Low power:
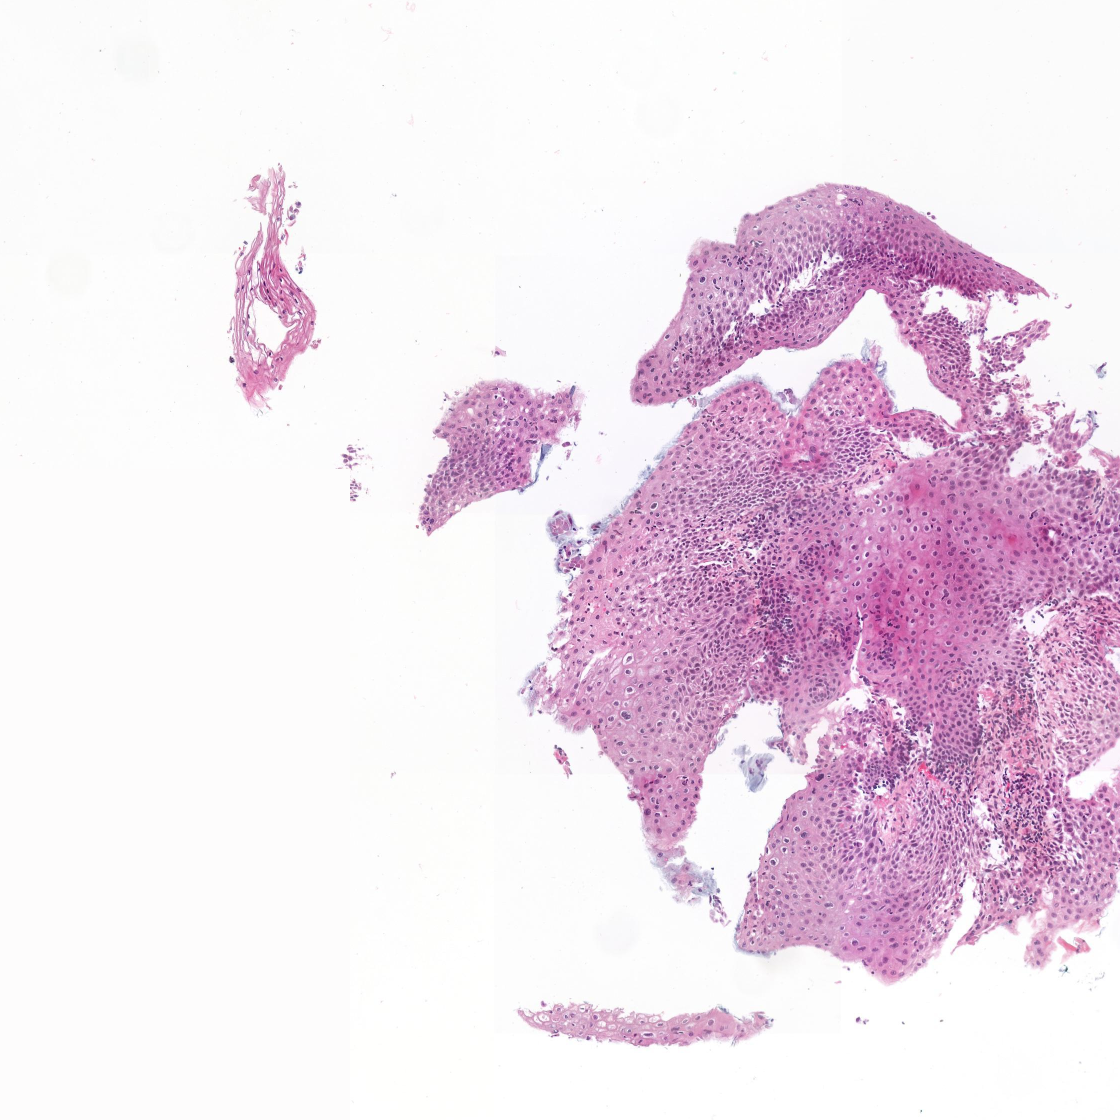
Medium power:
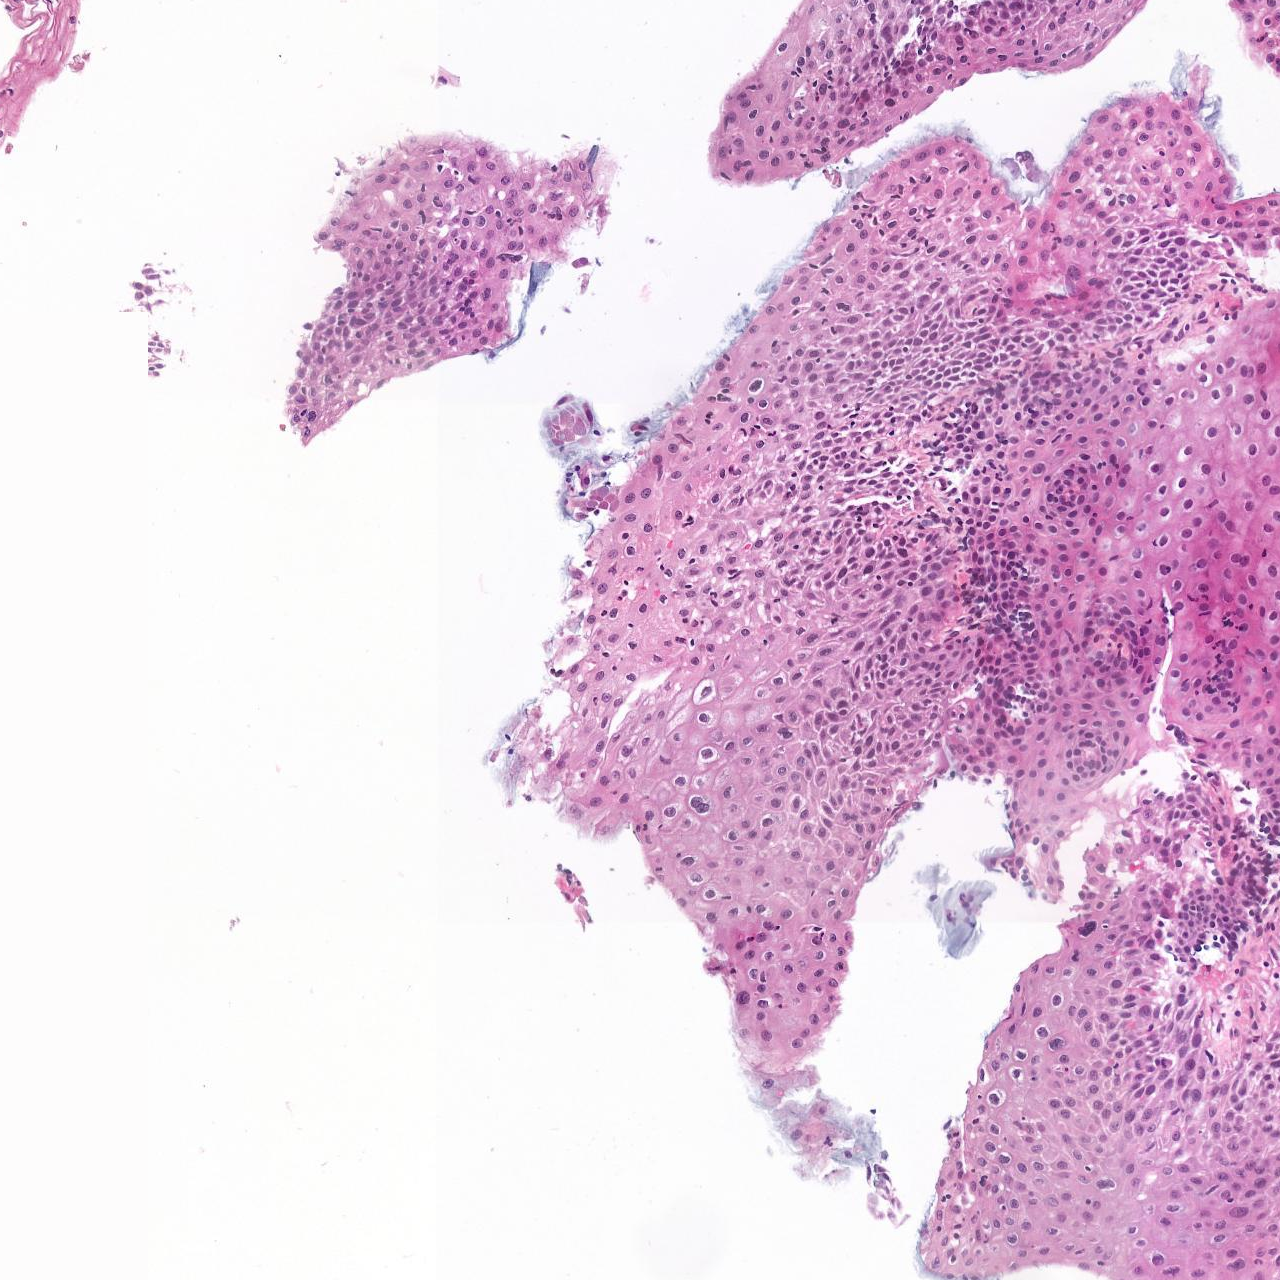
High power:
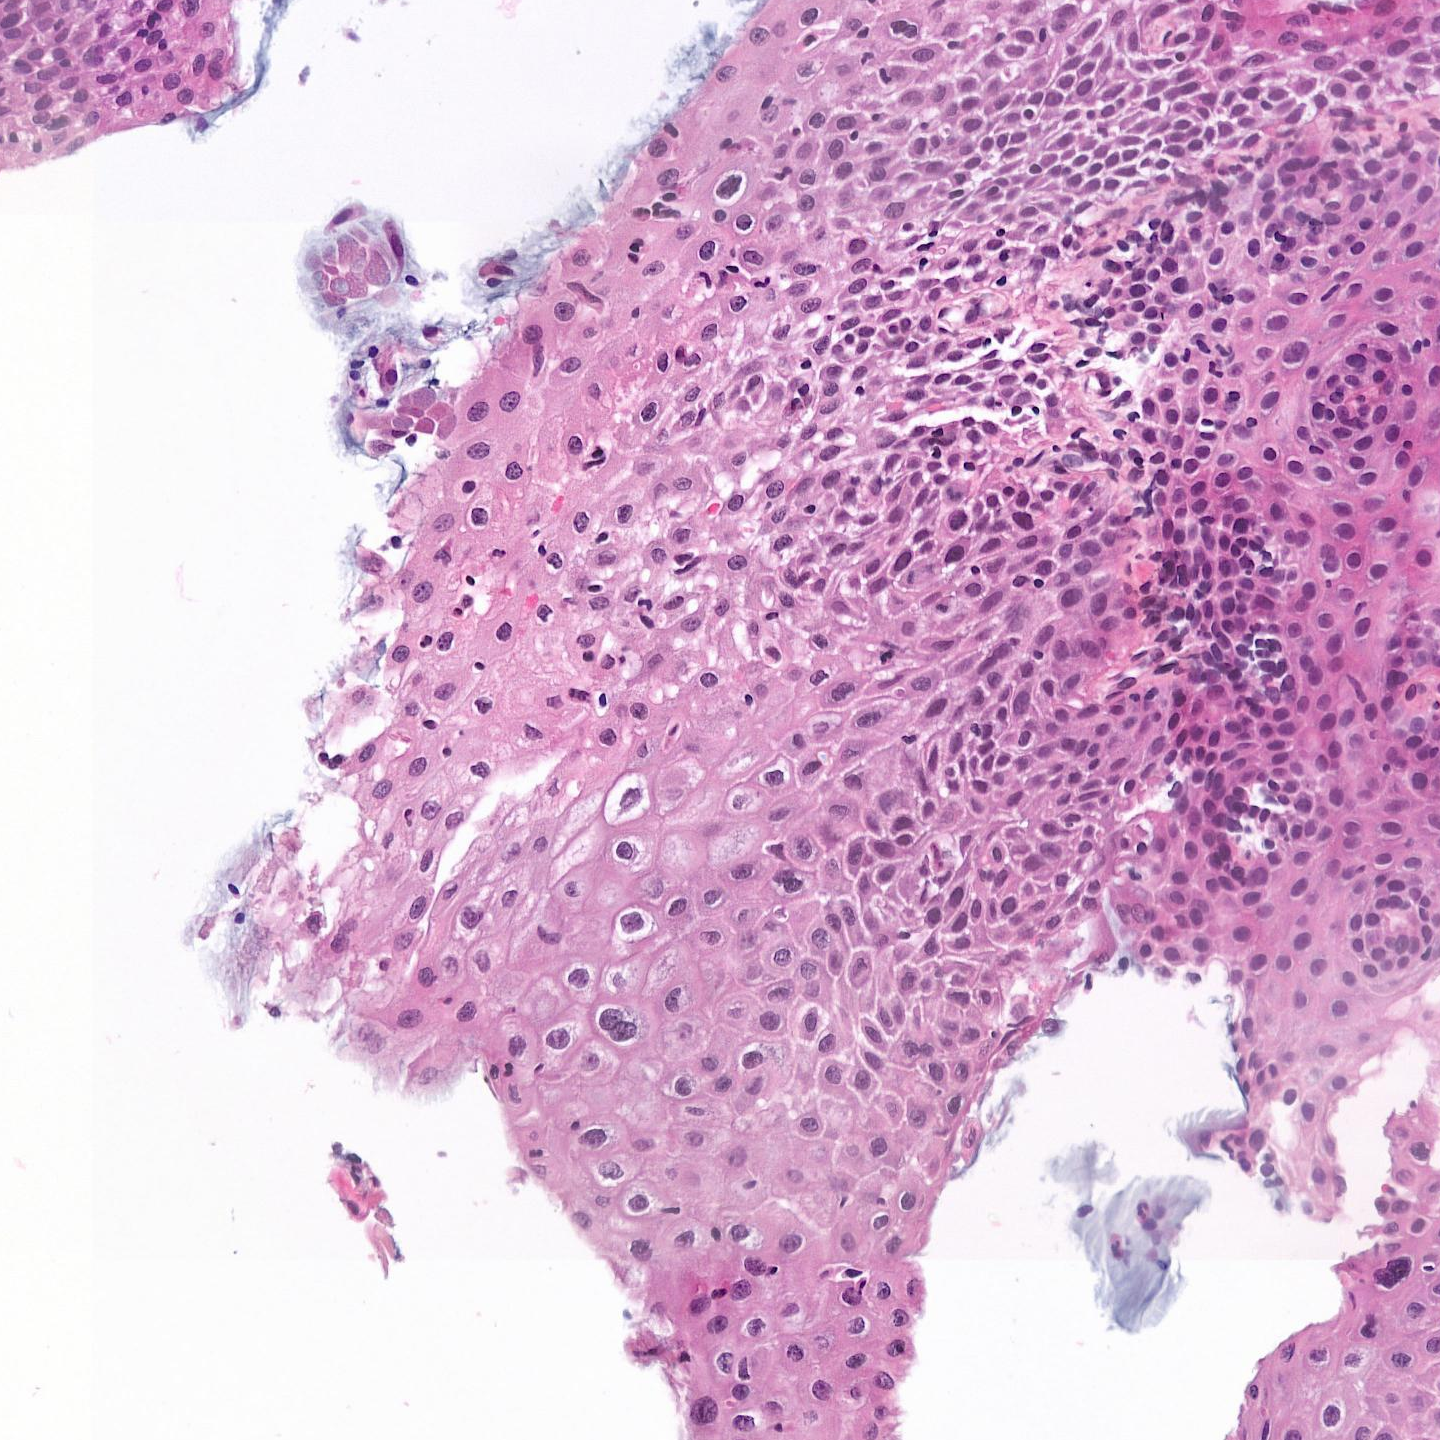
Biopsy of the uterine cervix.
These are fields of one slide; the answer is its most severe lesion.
Slide grade: low-grade squamous intraepithelial lesion.